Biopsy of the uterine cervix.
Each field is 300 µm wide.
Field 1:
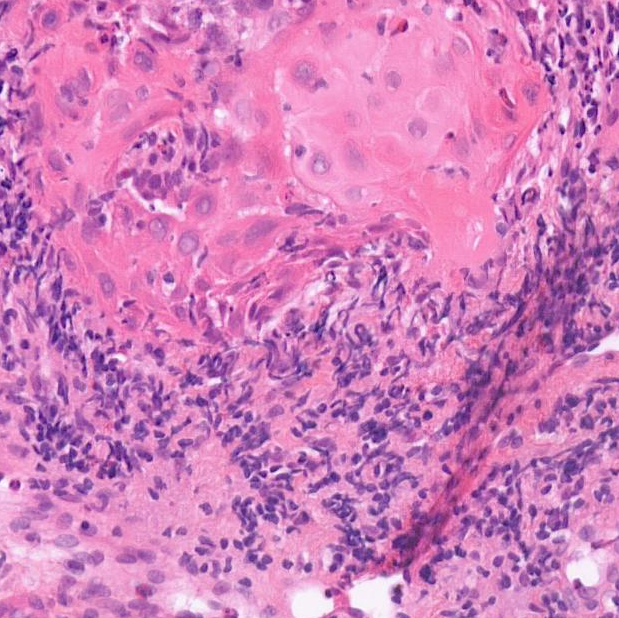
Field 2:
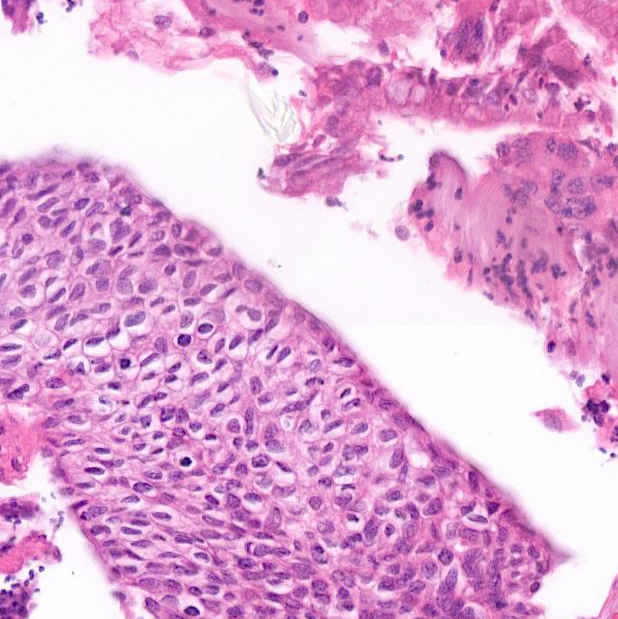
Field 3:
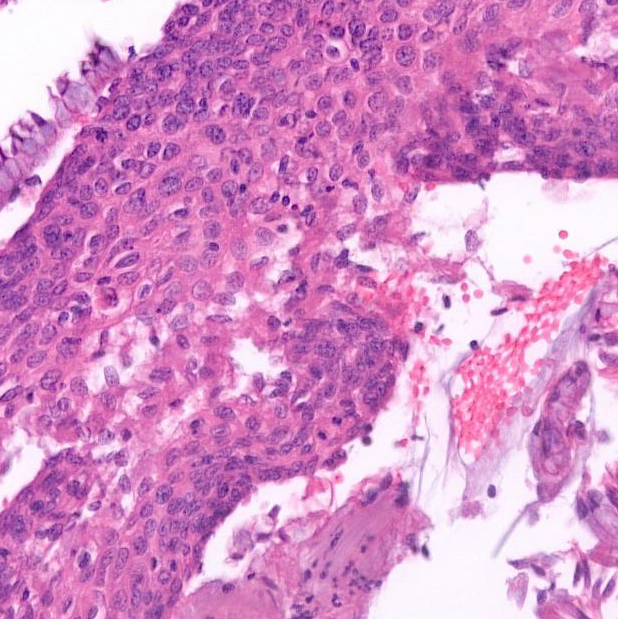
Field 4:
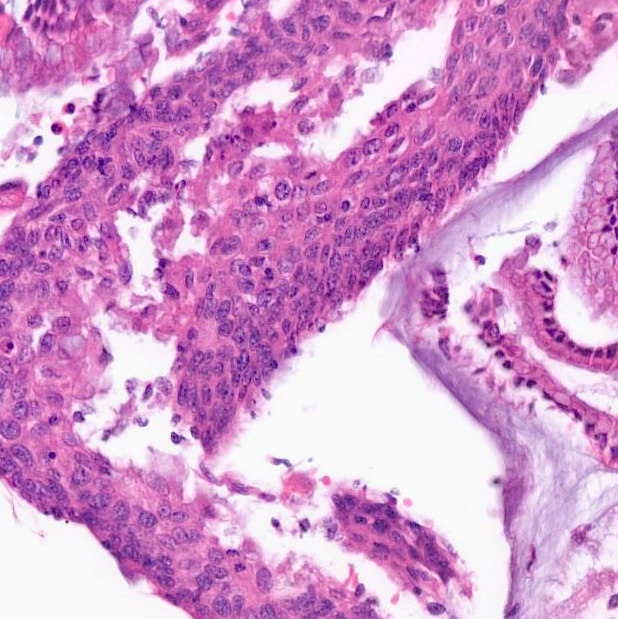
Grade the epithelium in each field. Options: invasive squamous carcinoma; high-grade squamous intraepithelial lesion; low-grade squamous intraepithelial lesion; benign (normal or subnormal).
Field 1: invasive squamous carcinoma.
Field 2: high-grade squamous intraepithelial lesion.
Field 3: low-grade squamous intraepithelial lesion.
Field 4: low-grade squamous intraepithelial lesion.